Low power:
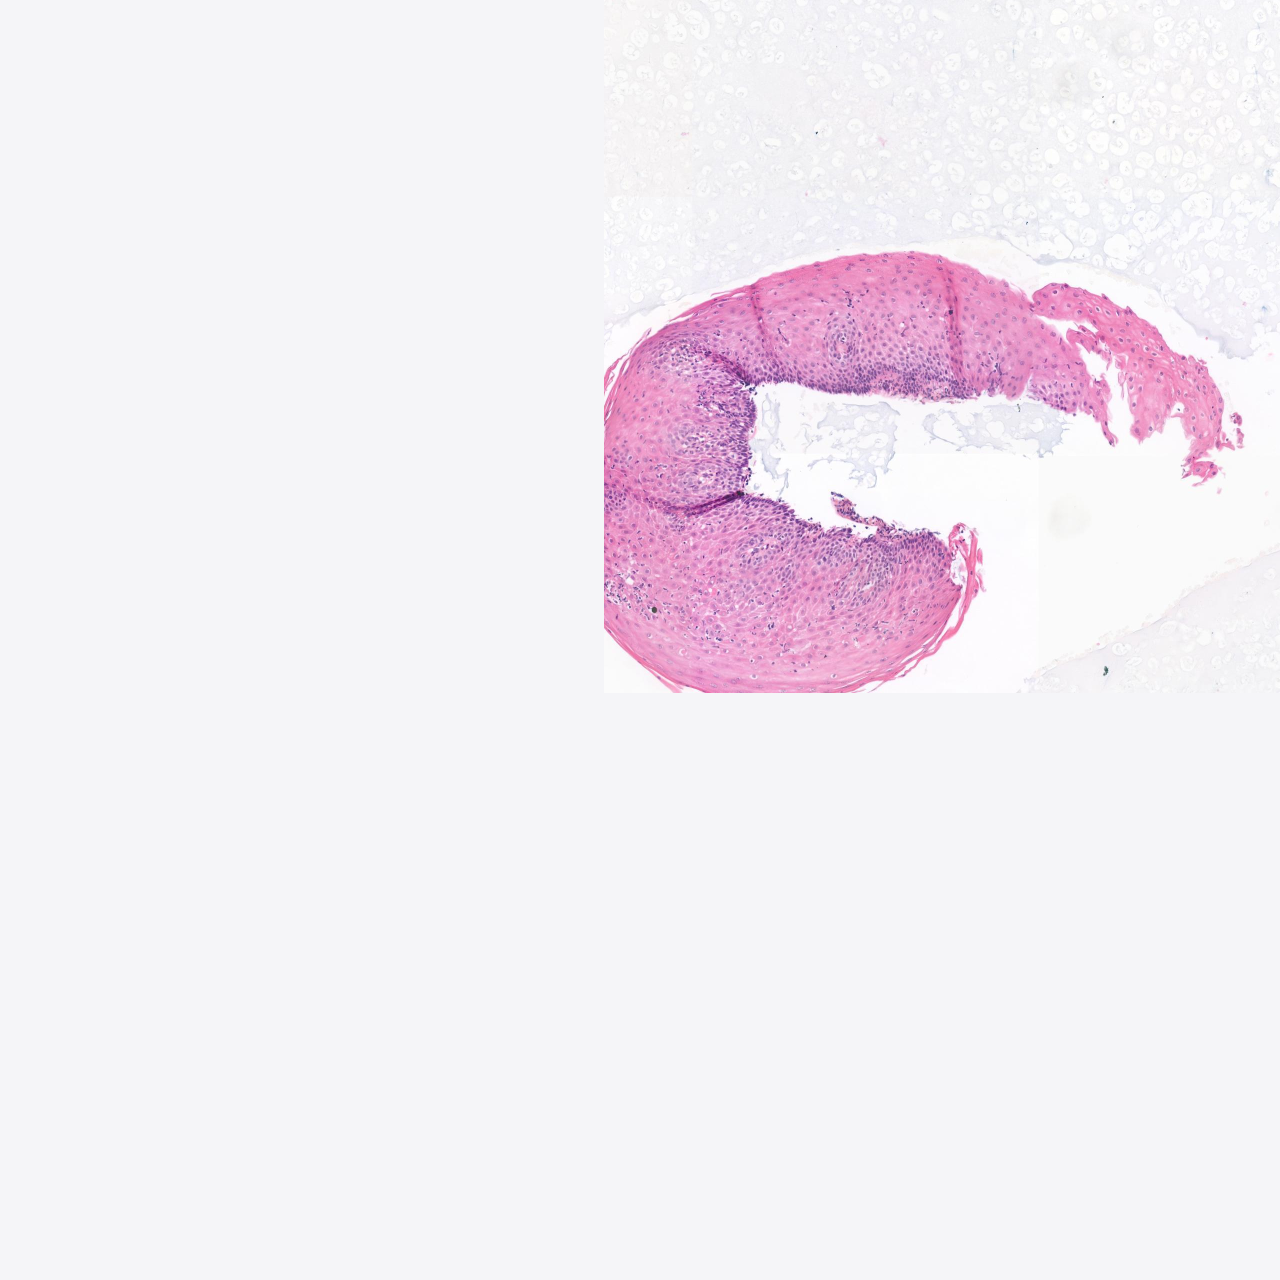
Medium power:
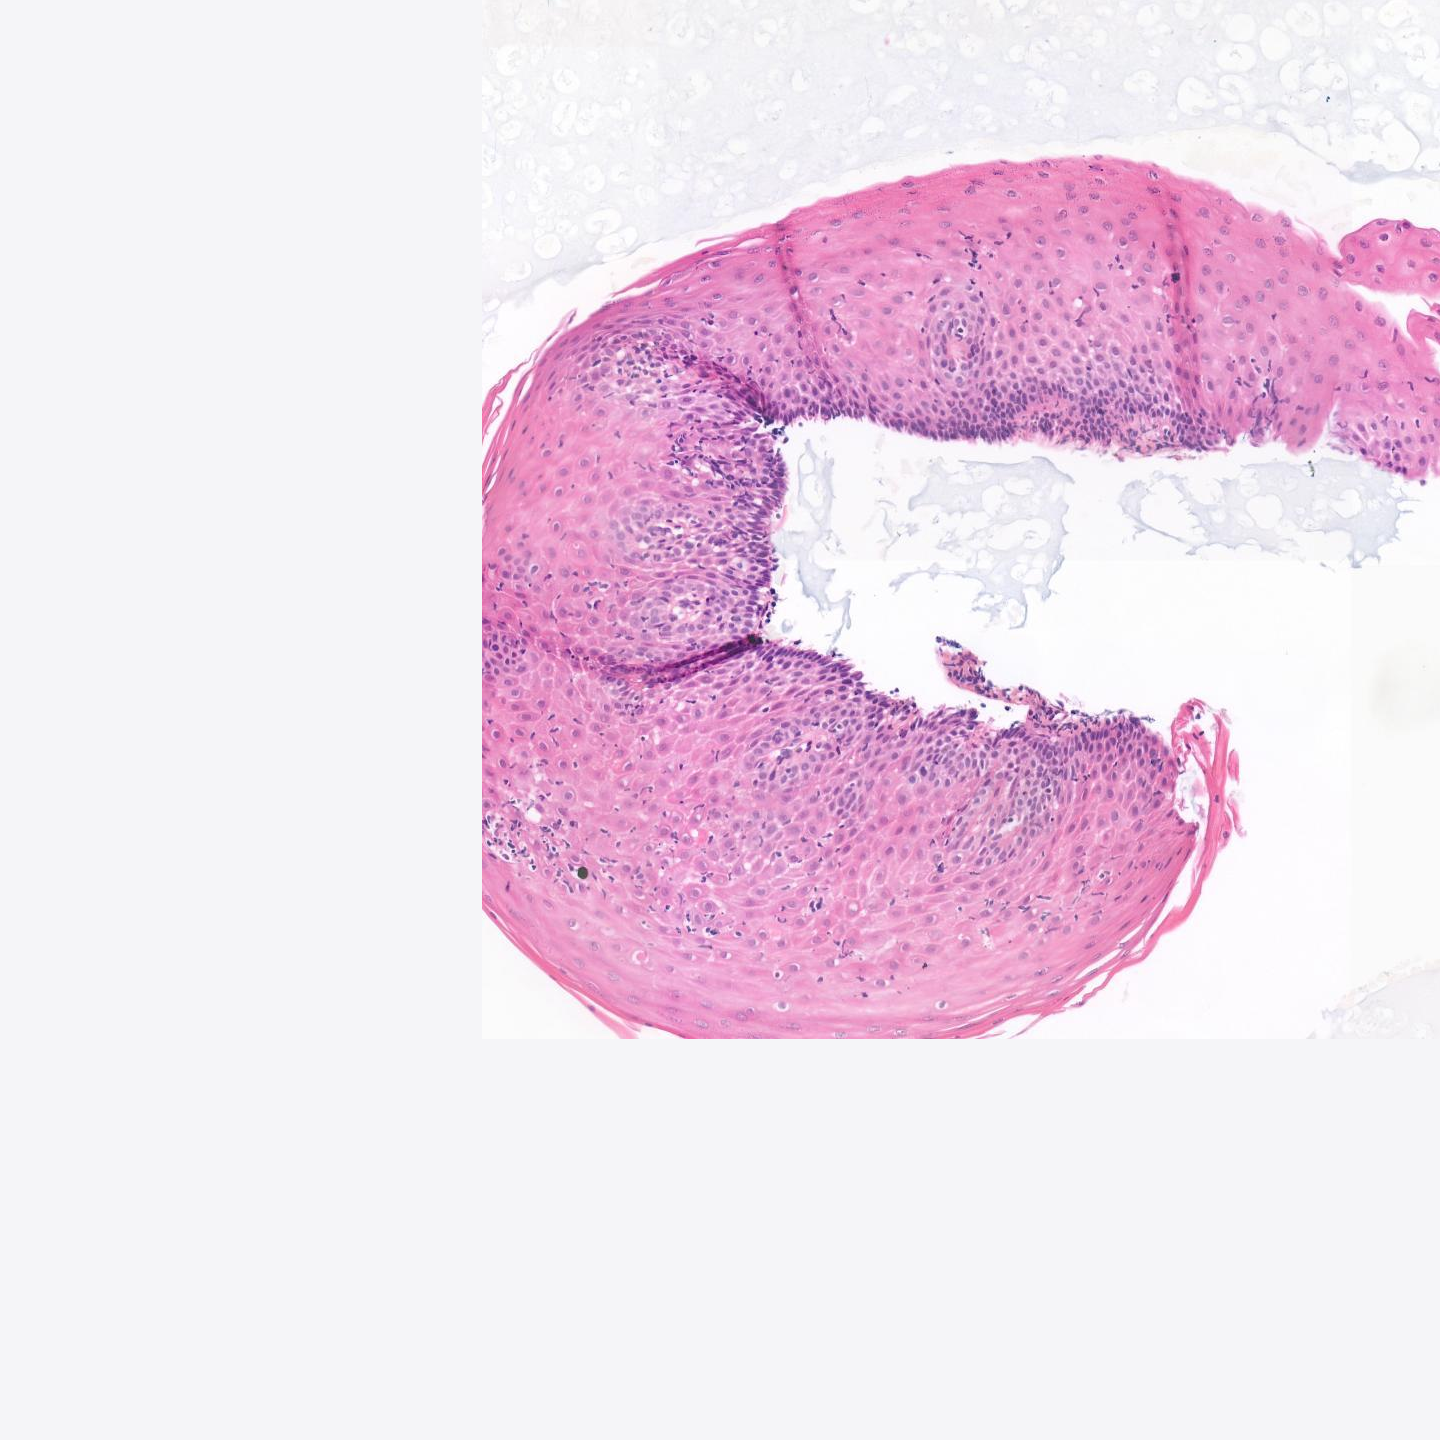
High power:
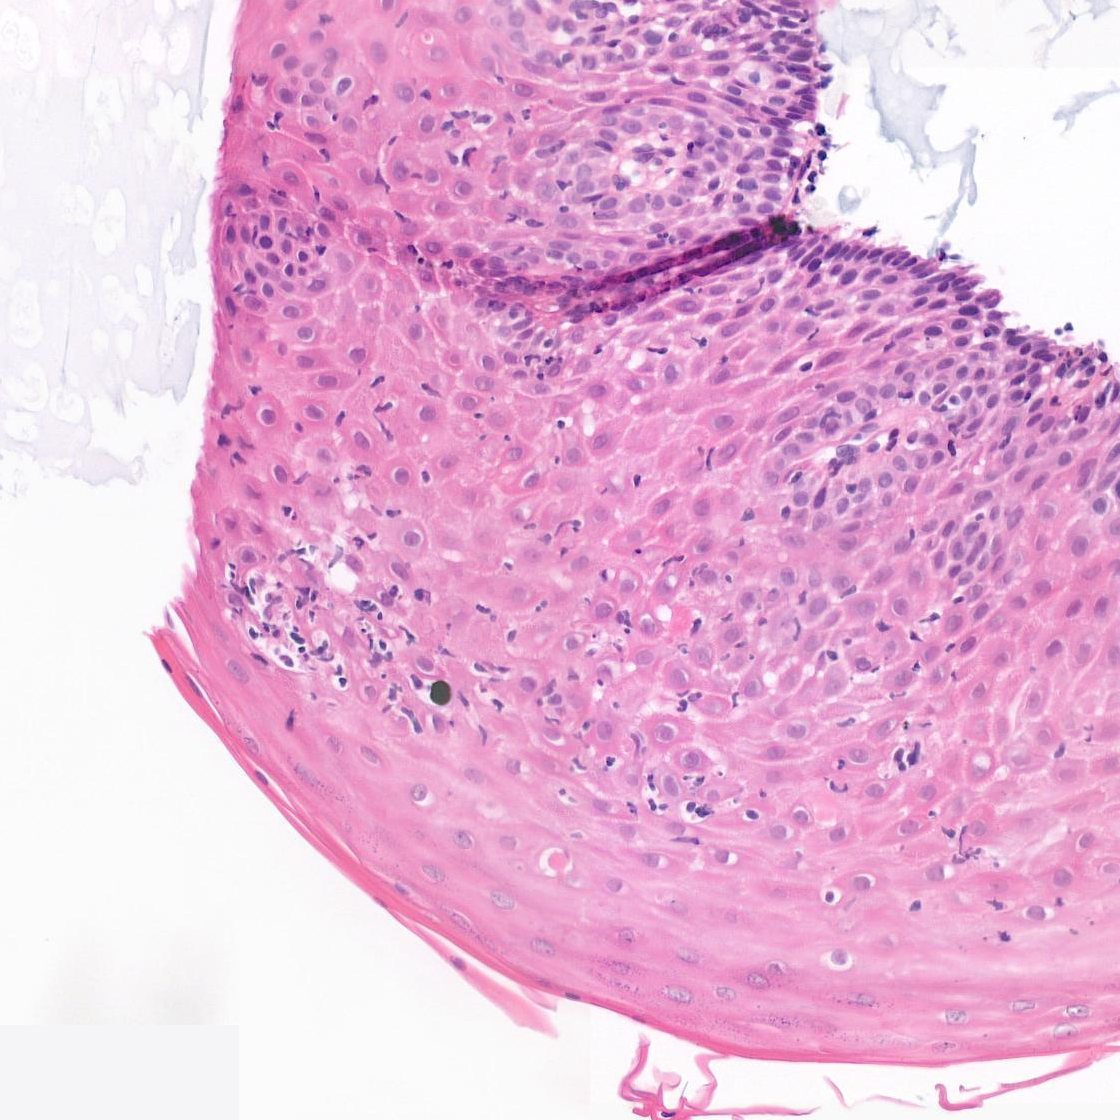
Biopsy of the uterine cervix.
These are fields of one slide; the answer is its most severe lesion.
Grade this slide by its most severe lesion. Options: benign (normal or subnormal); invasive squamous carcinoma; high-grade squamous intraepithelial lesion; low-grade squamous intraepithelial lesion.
Benign (normal or subnormal).